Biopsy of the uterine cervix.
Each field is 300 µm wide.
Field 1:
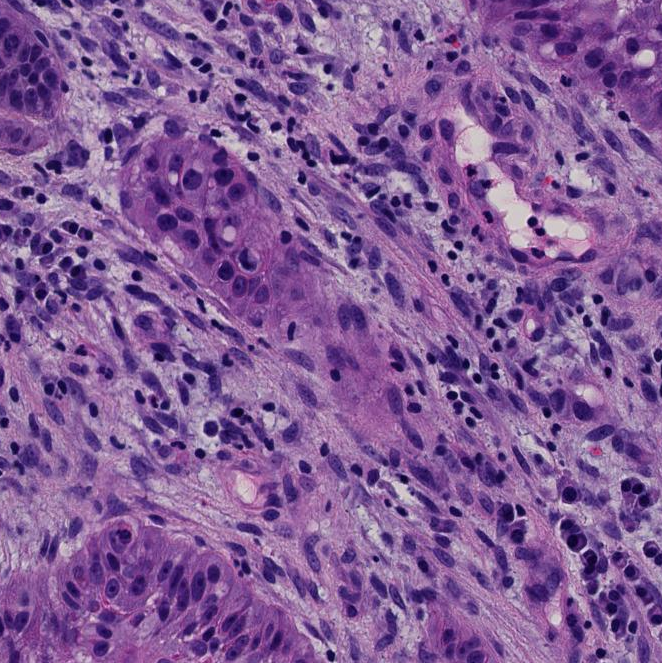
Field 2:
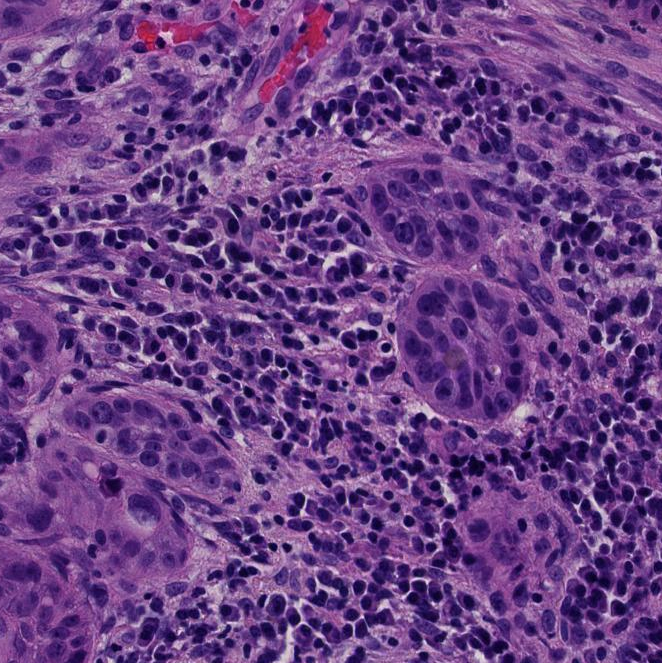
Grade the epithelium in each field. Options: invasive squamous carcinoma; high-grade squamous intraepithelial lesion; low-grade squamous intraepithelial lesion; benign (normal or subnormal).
Field 1: invasive squamous carcinoma.
Field 2: invasive squamous carcinoma.